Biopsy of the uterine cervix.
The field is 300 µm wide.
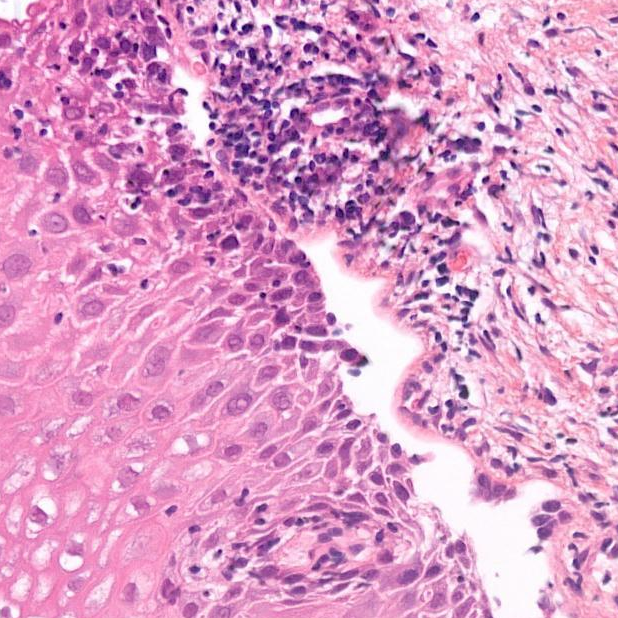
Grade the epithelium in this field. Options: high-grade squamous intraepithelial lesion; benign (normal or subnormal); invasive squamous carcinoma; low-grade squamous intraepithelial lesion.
Low-grade squamous intraepithelial lesion.